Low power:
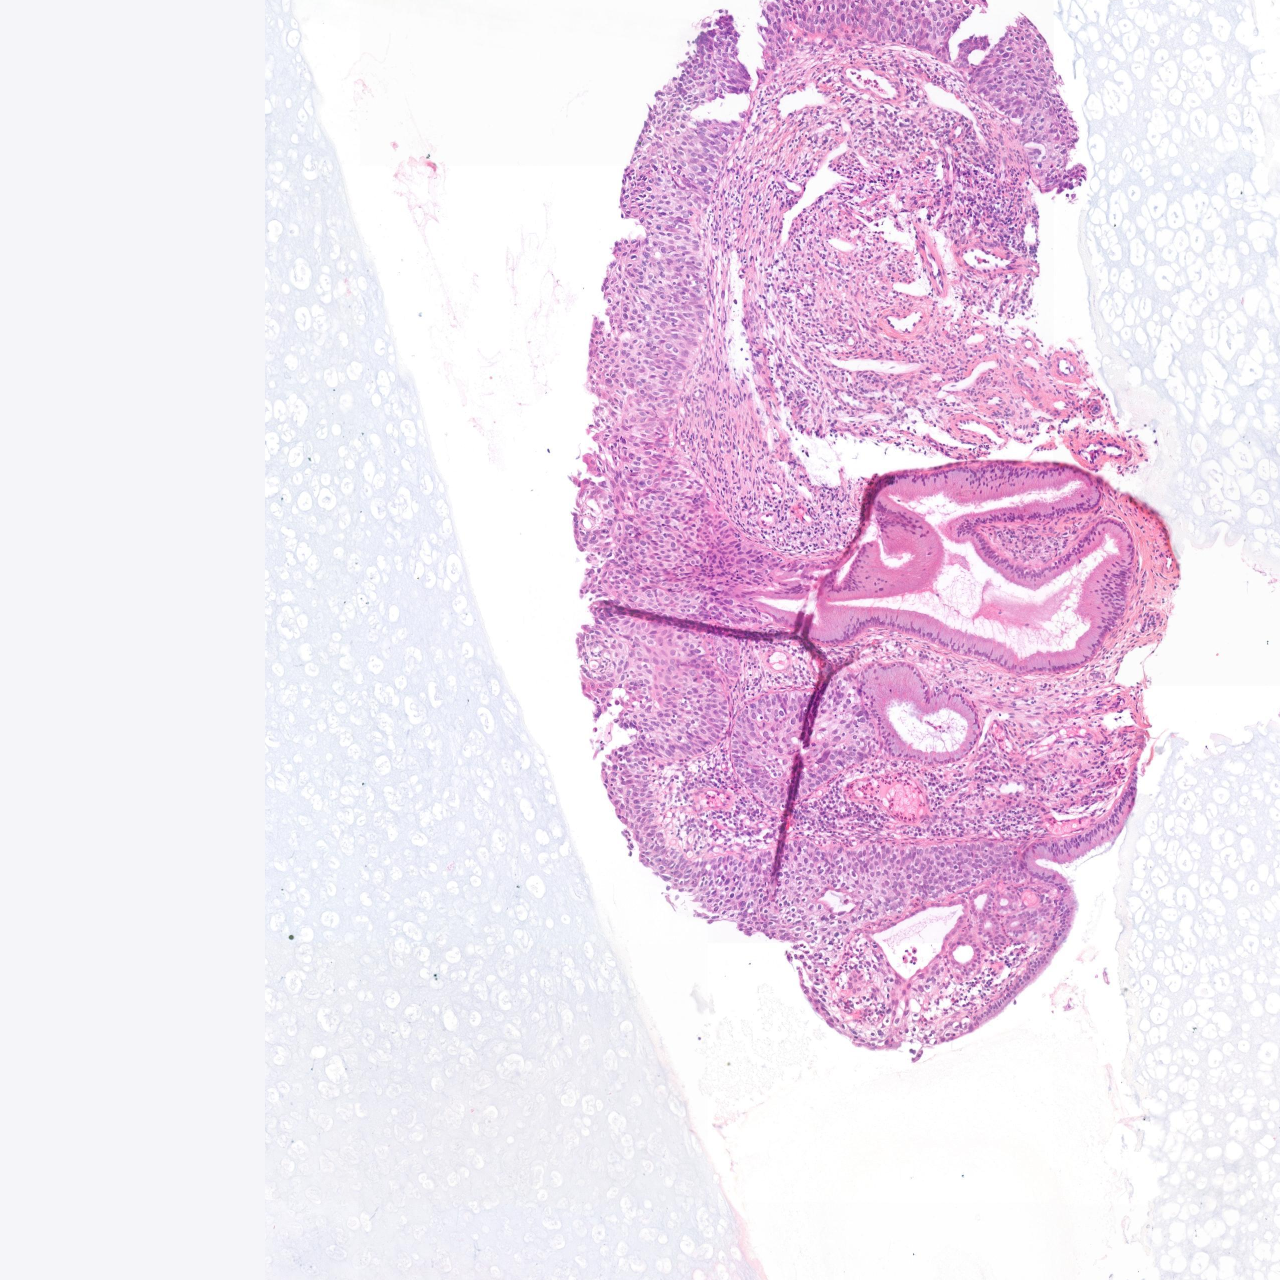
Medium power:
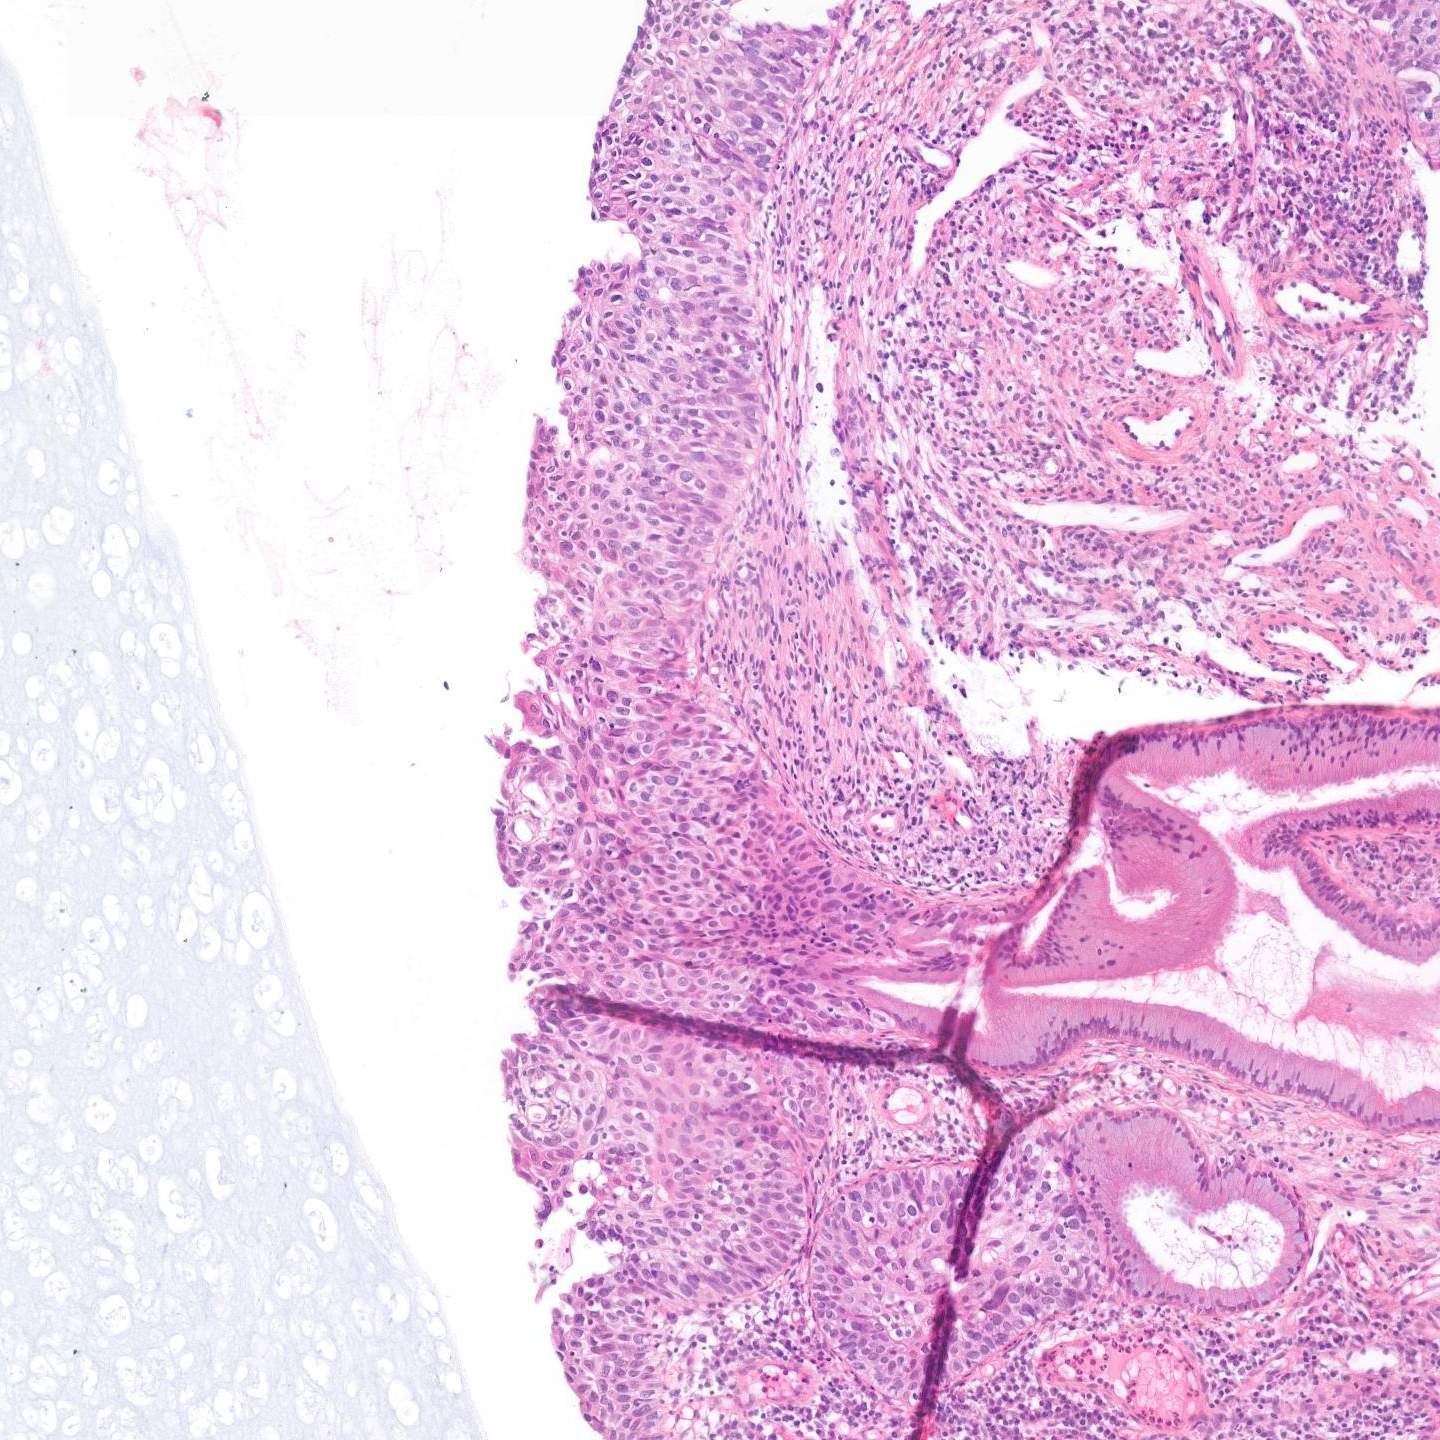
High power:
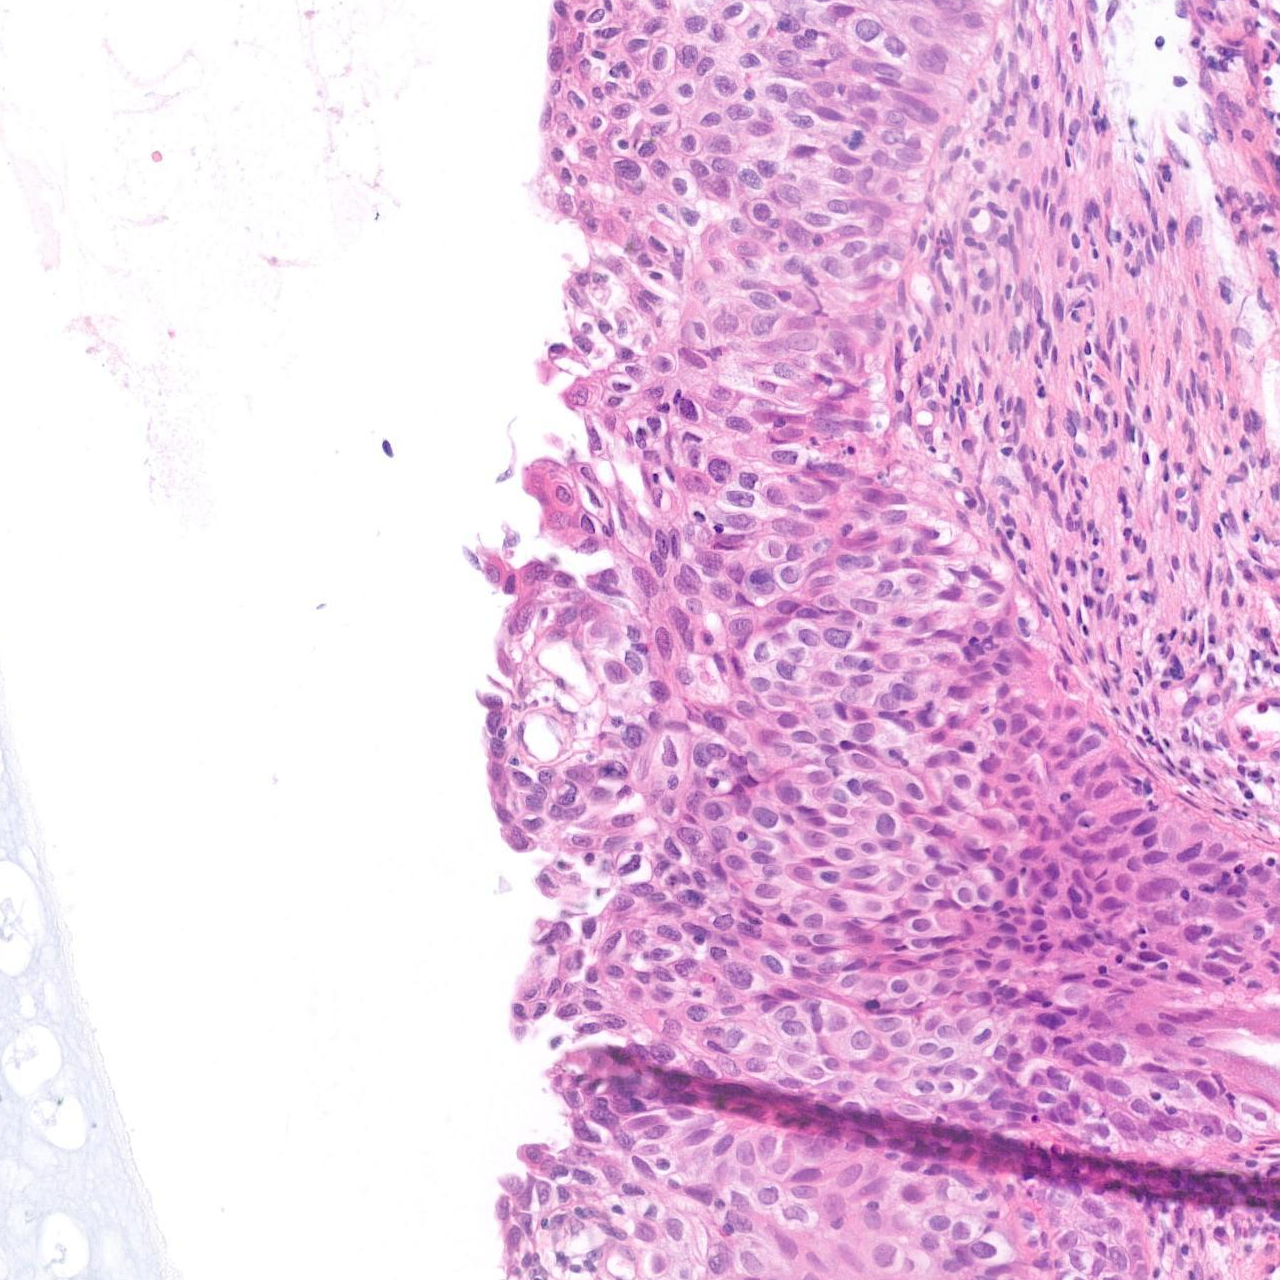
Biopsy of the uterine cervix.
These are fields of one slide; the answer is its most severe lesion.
Most severe finding on the slide: HSIL (high-grade squamous intraepithelial lesion).